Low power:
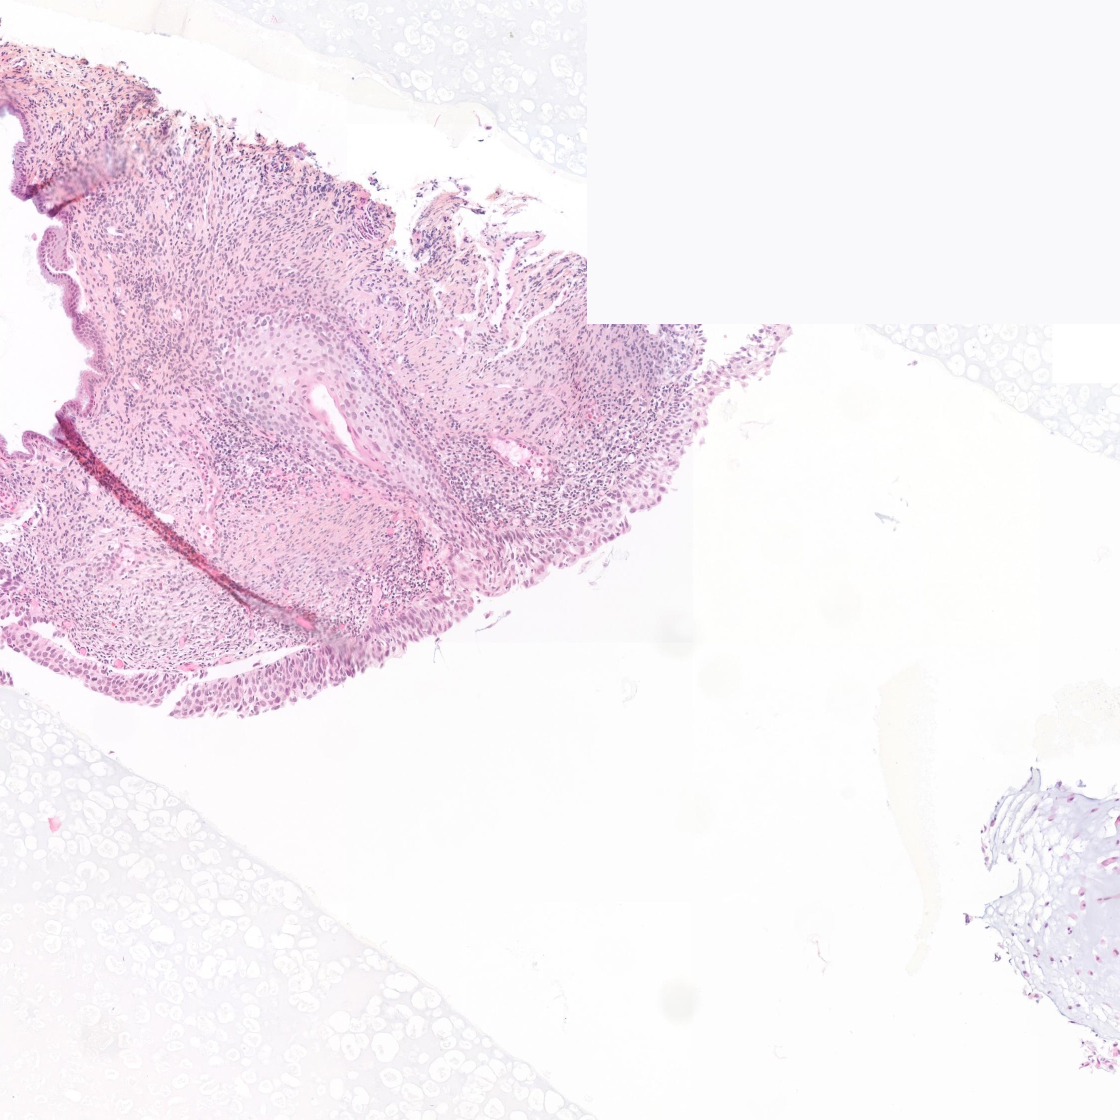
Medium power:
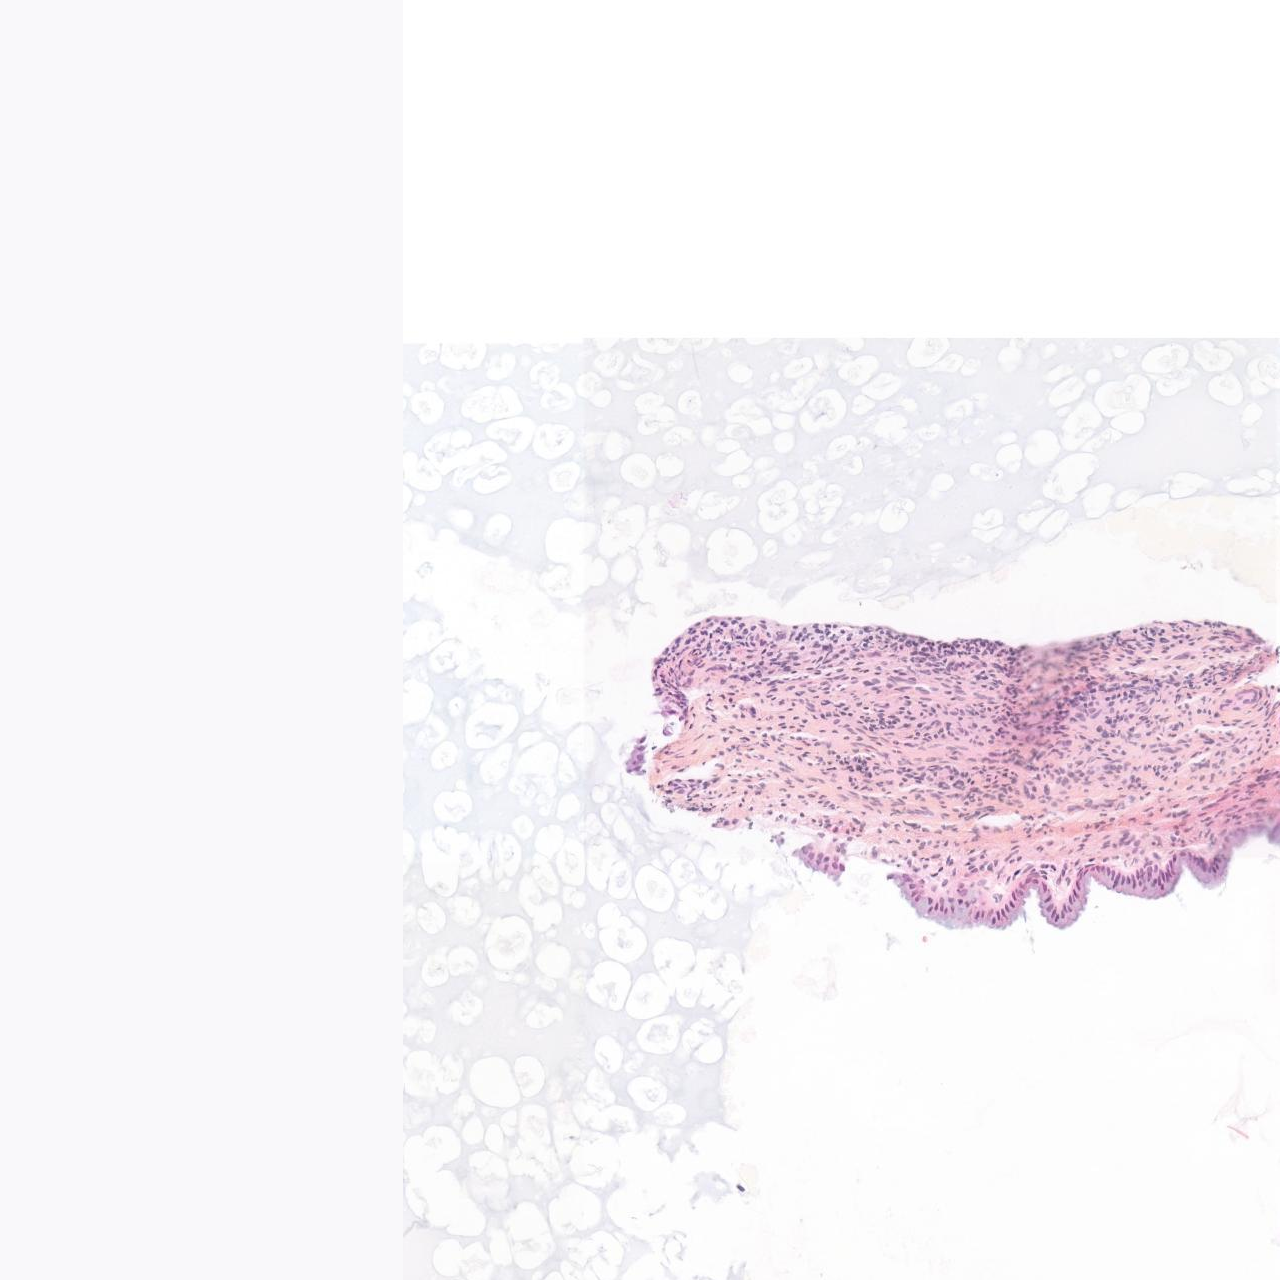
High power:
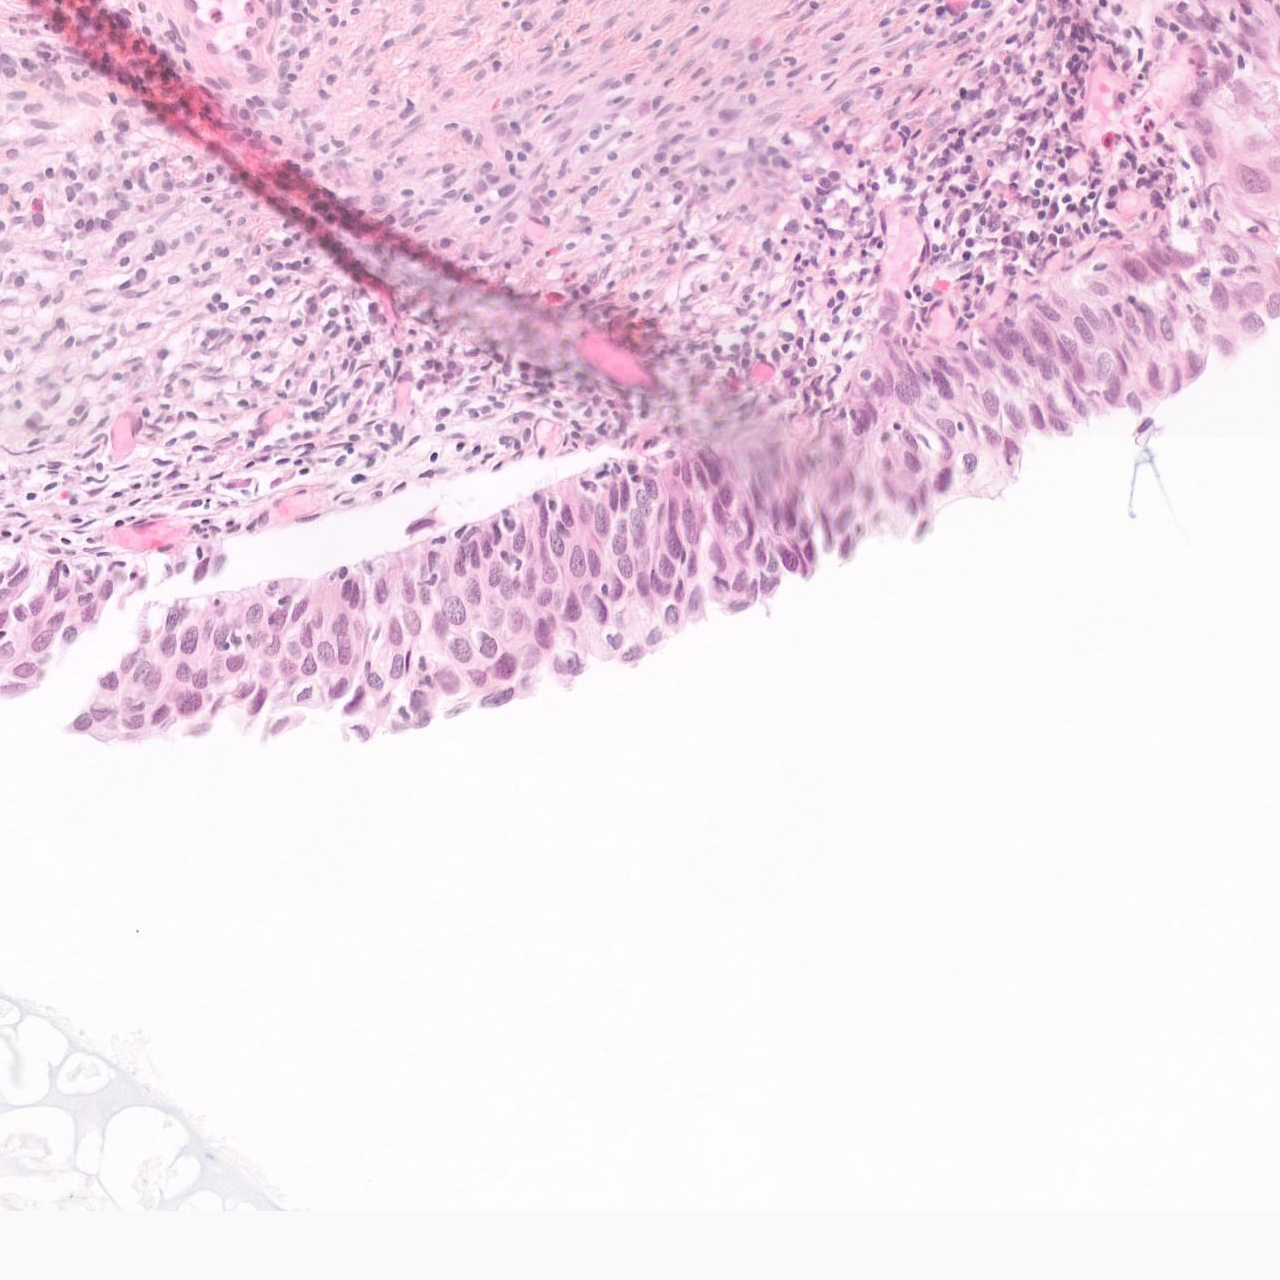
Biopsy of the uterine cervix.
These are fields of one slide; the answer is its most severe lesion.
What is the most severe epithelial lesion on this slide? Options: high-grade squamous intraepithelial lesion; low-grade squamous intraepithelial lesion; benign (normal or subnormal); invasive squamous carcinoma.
High-grade squamous intraepithelial lesion.